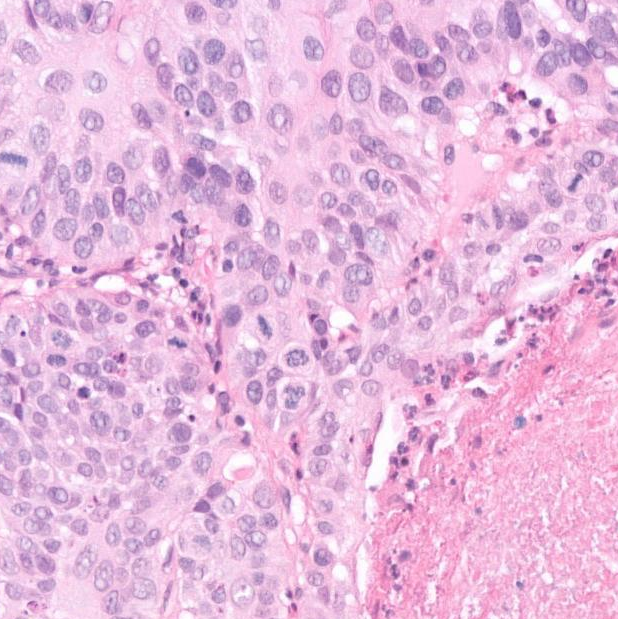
Biopsy of the uterine cervix.
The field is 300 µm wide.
Invasive squamous carcinoma.